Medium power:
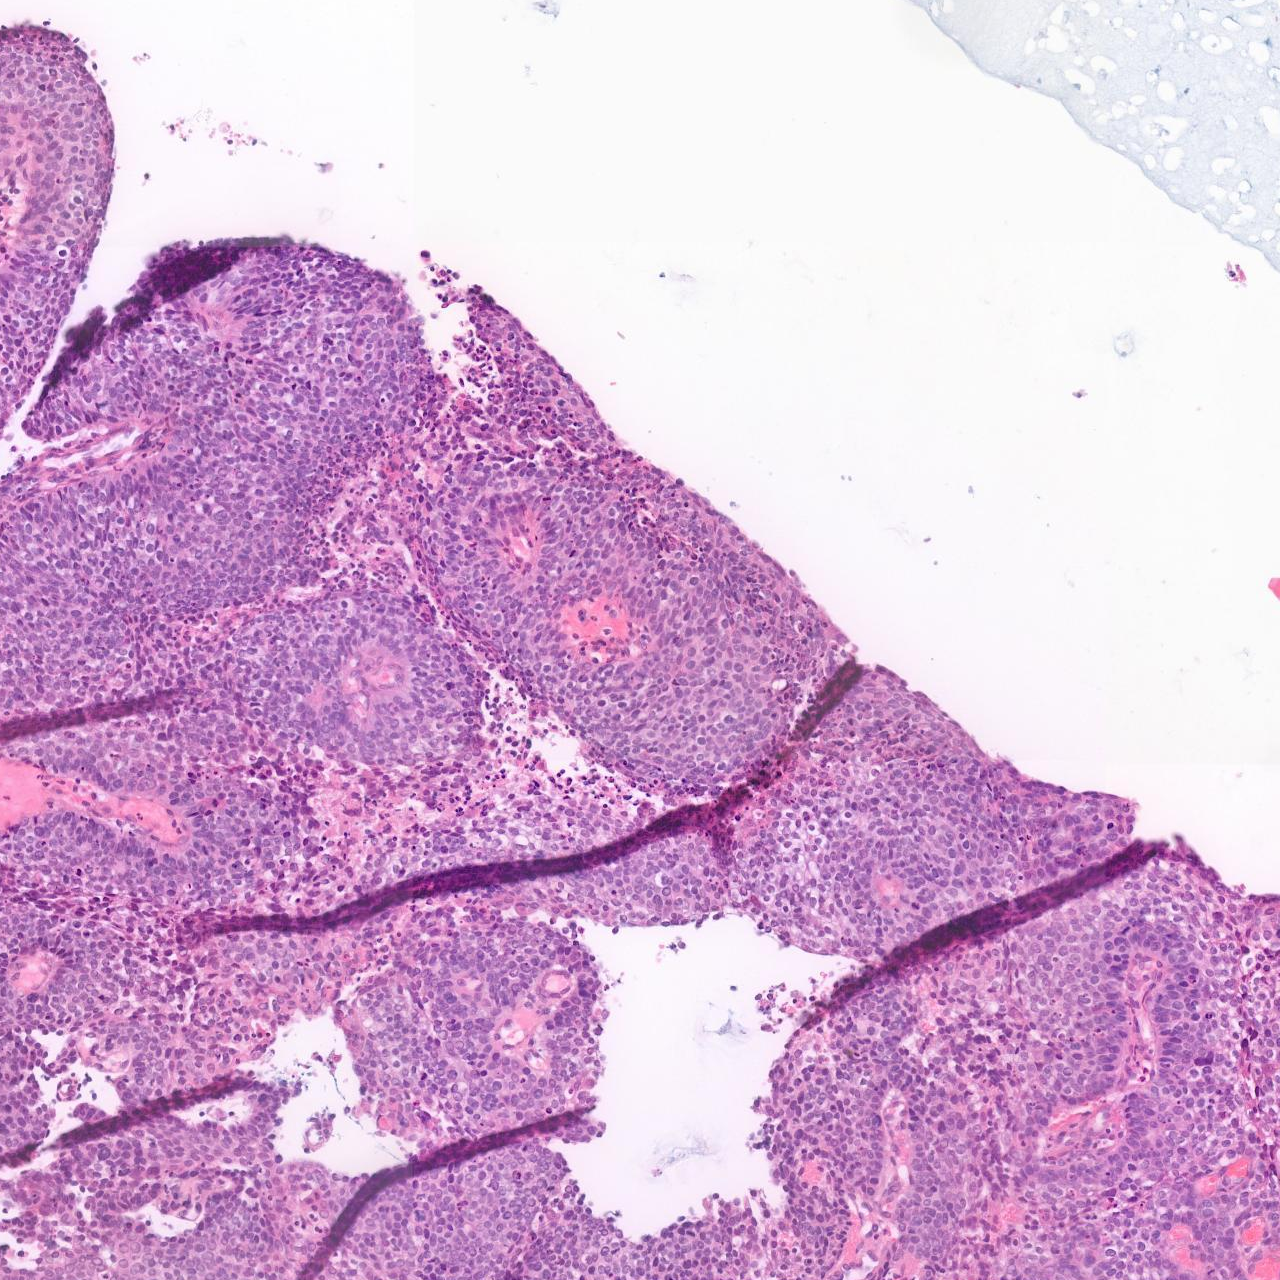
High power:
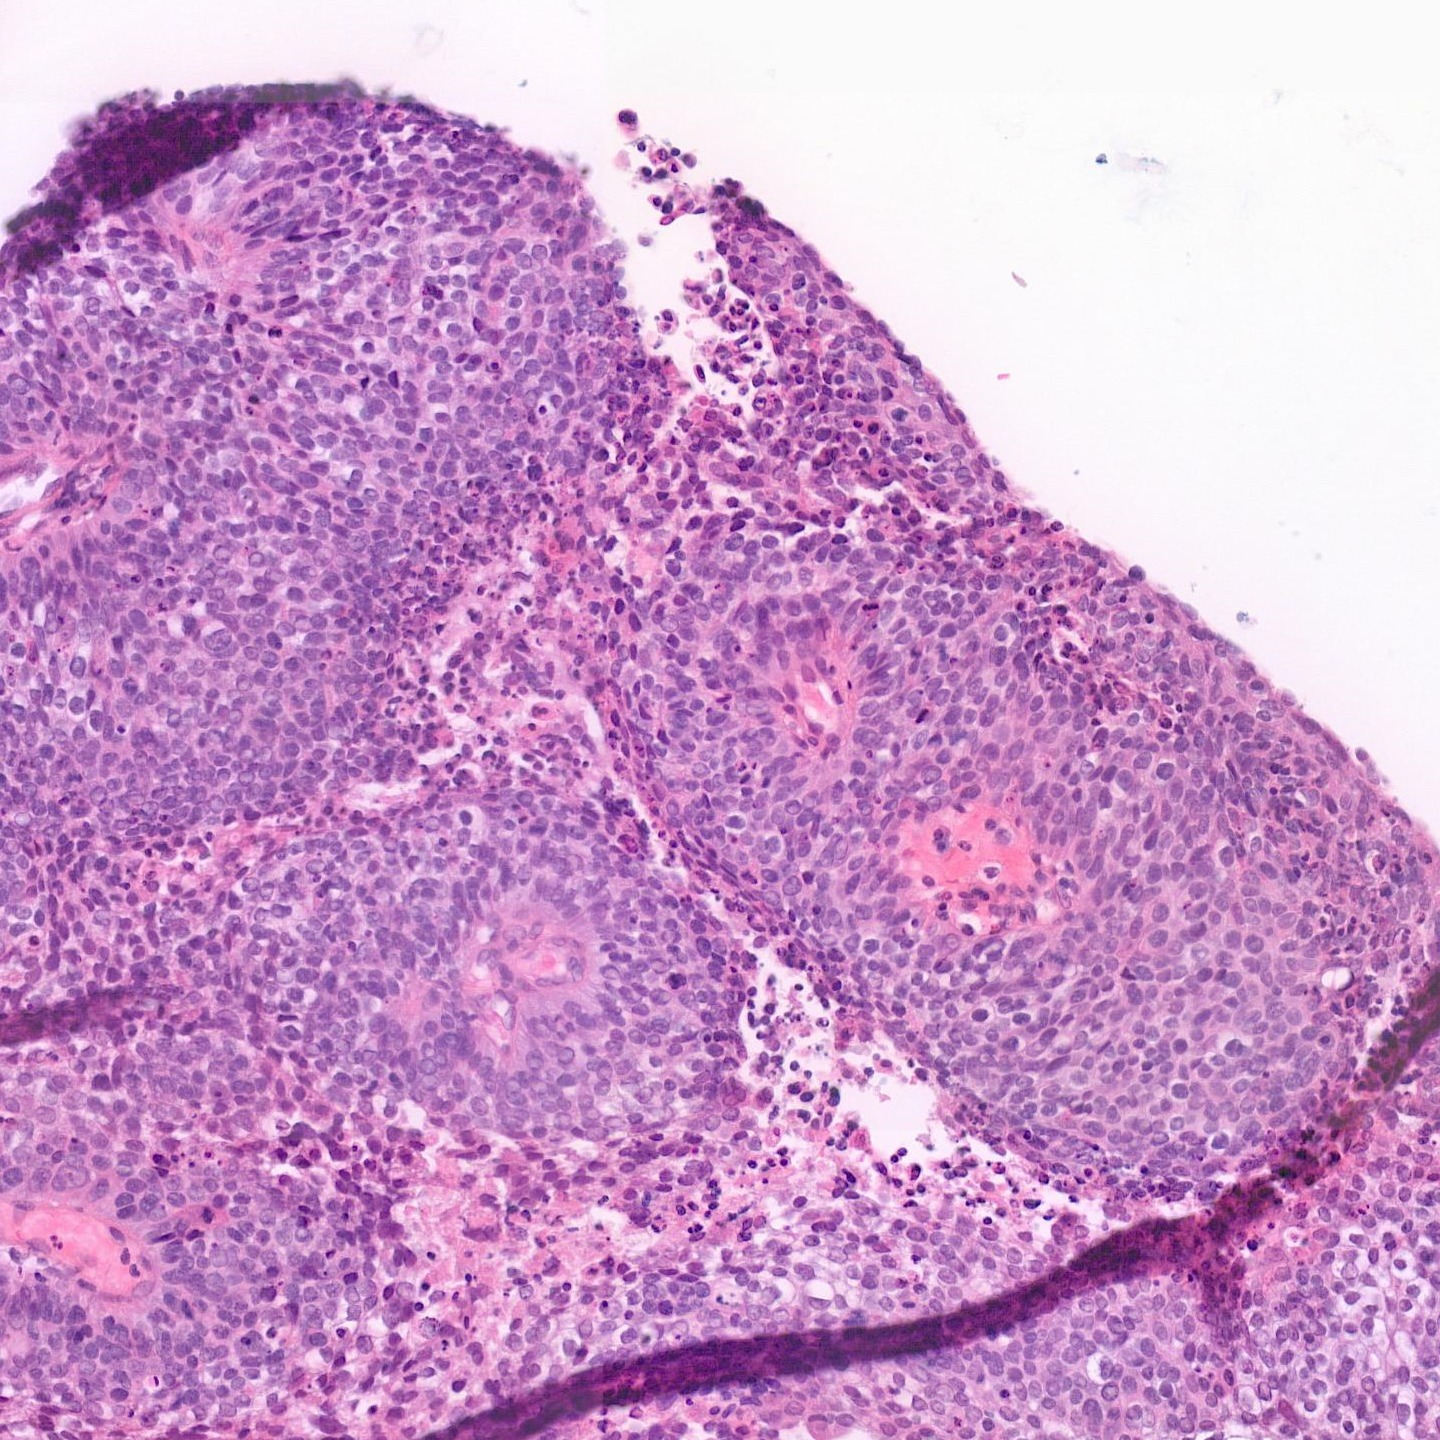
Biopsy of the uterine cervix.
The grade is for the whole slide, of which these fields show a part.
Slide grade: invasive squamous carcinoma.